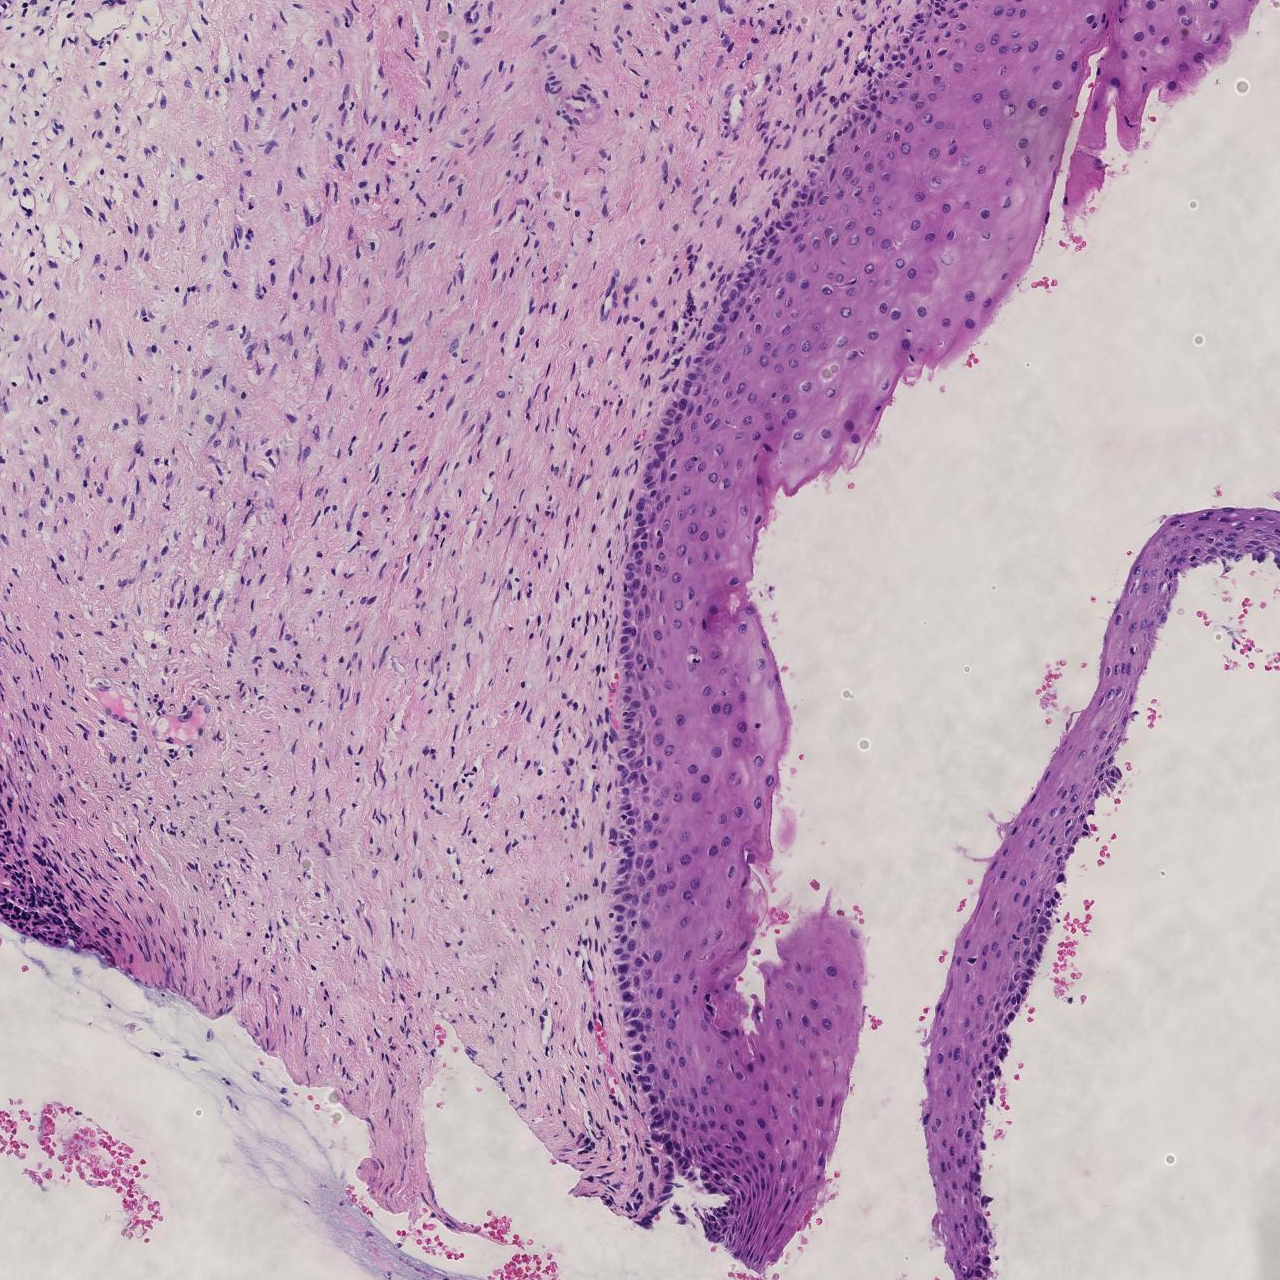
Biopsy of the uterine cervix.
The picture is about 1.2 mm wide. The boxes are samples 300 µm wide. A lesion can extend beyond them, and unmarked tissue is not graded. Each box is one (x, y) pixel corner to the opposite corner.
Benign (normal or subnormal): (560, 146) to (891, 477); (457, 504) to (788, 835); (464, 850) to (795, 1181)